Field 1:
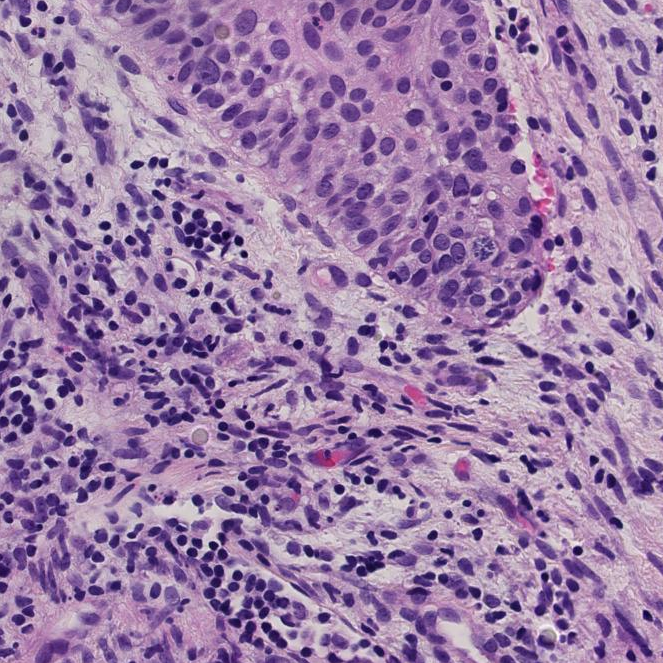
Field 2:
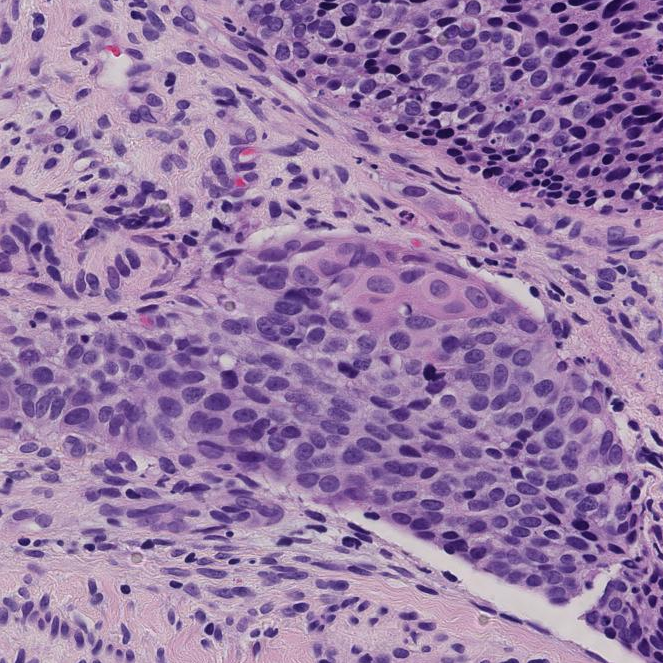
Cervical biopsy.
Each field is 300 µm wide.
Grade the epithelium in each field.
Field 1: invasive squamous carcinoma.
Field 2: invasive squamous carcinoma.